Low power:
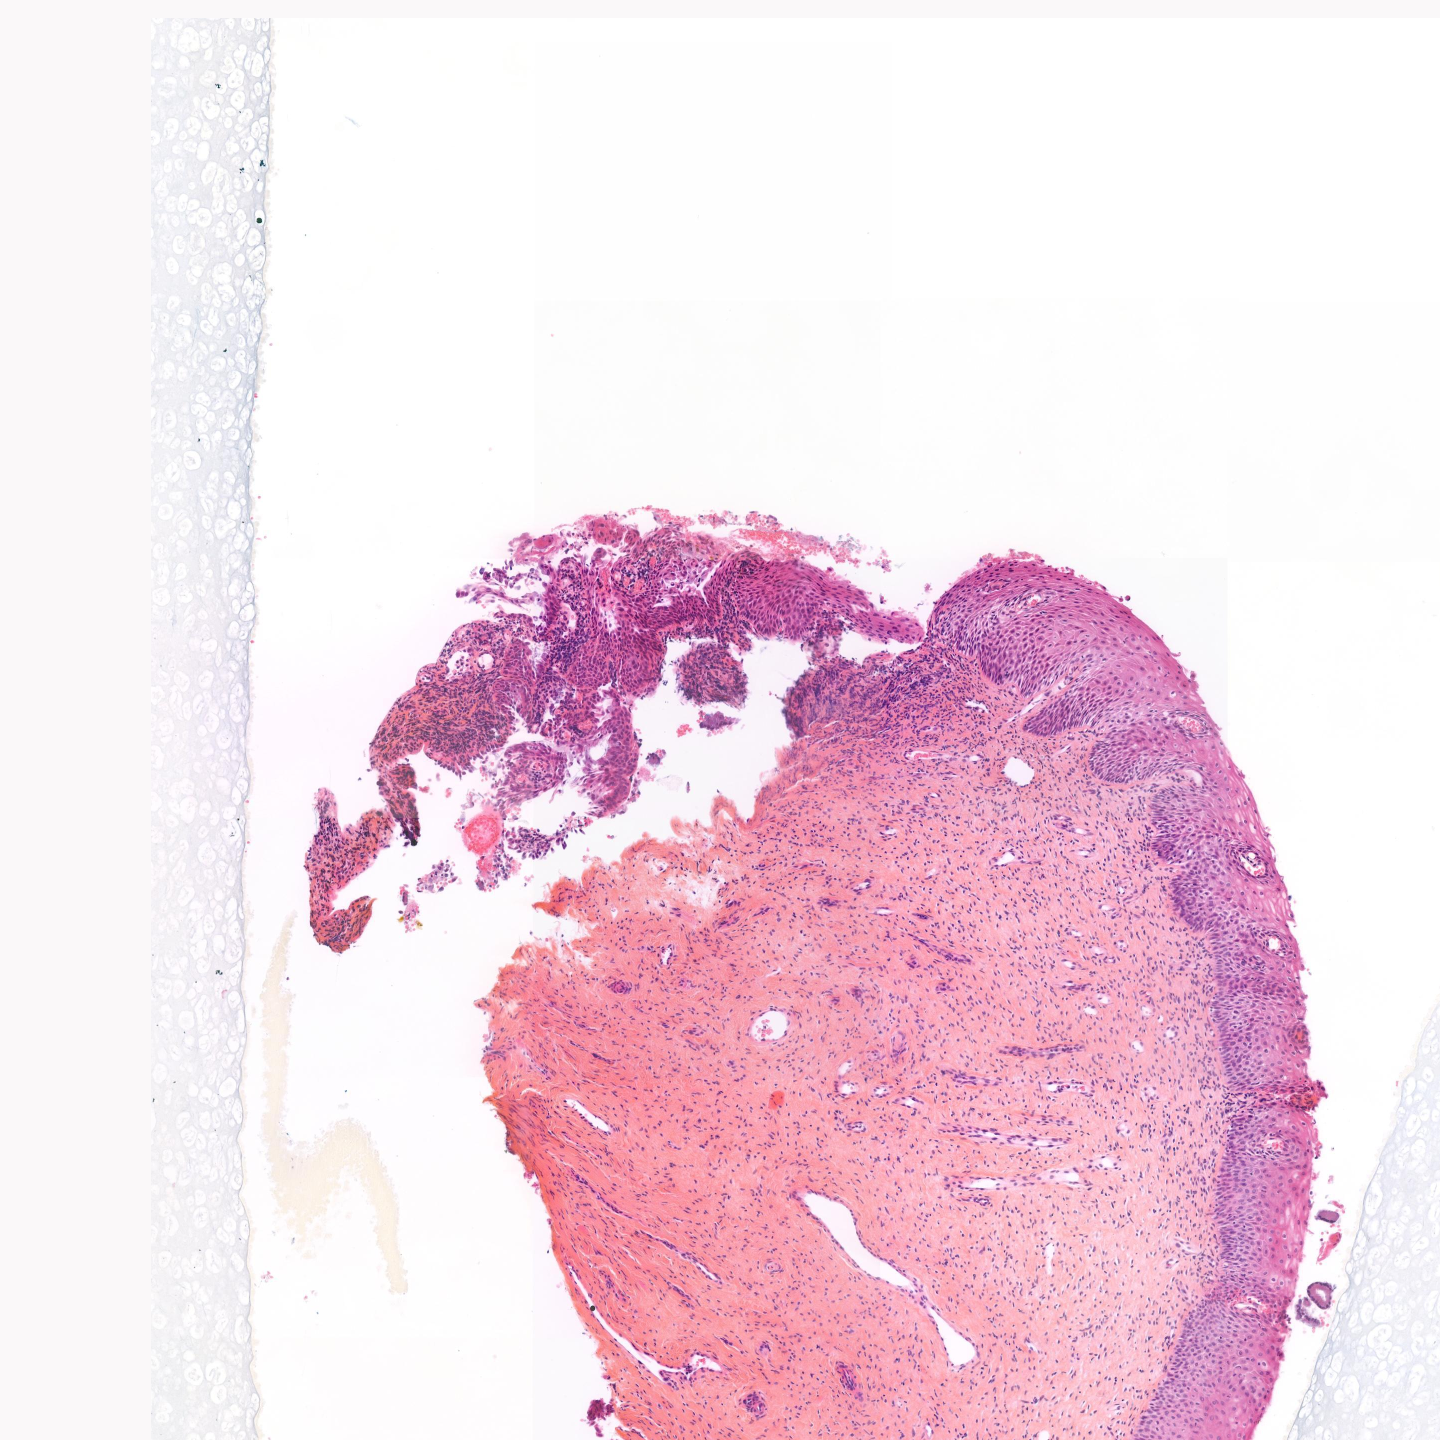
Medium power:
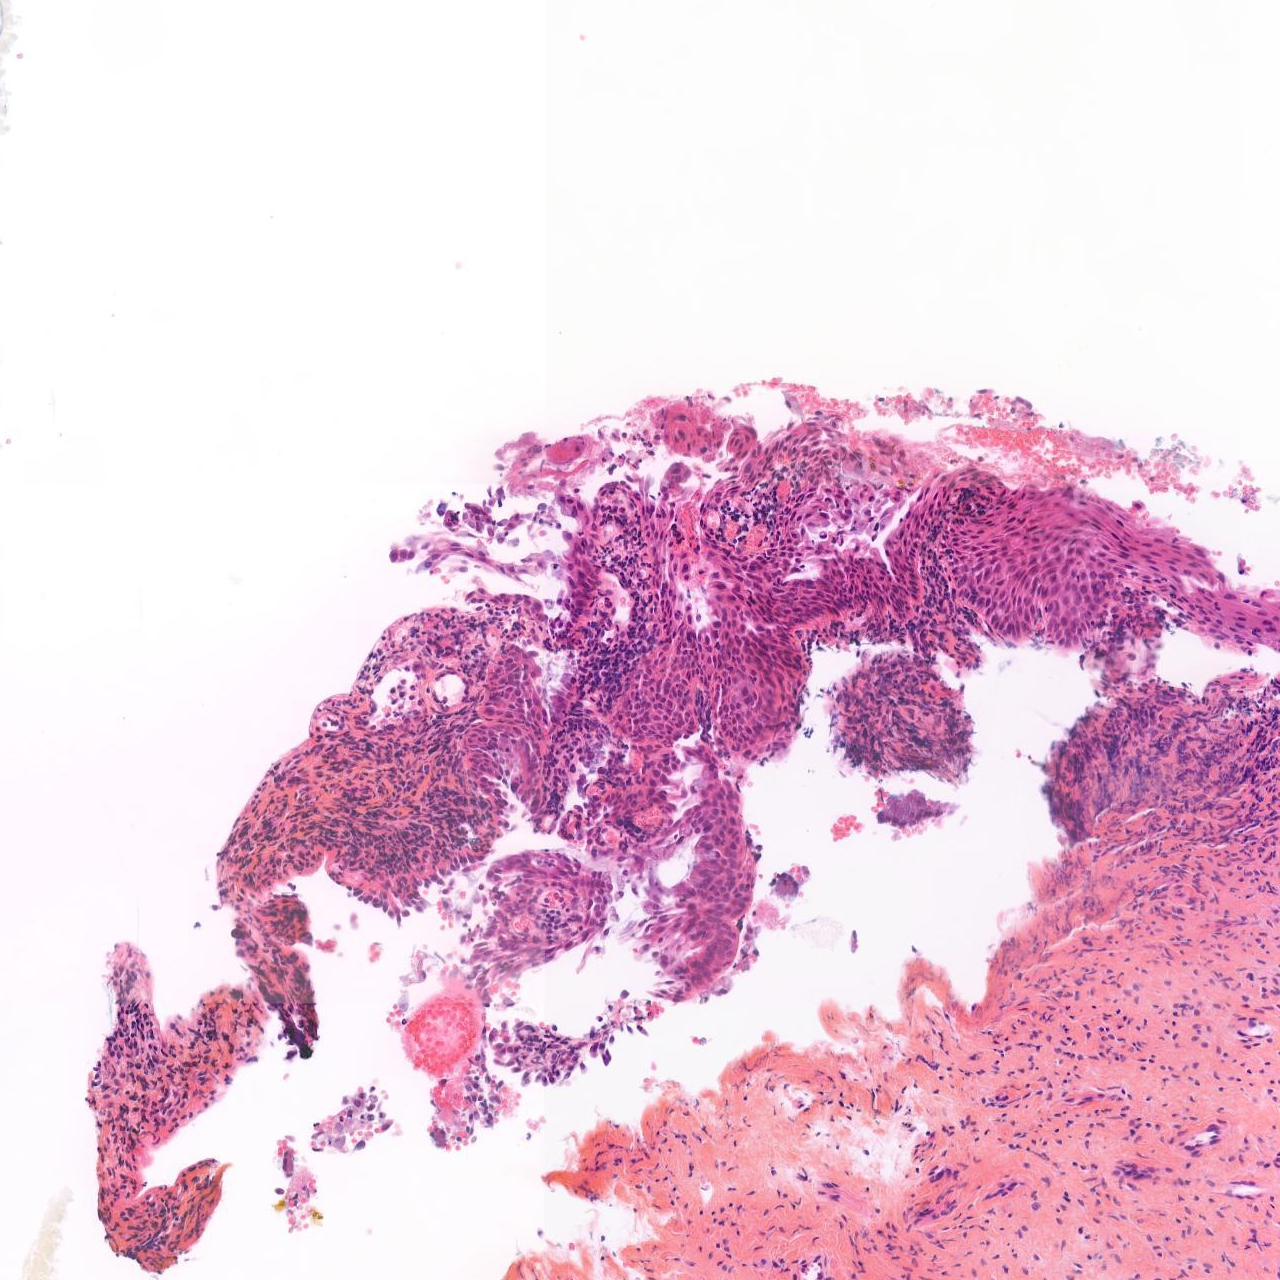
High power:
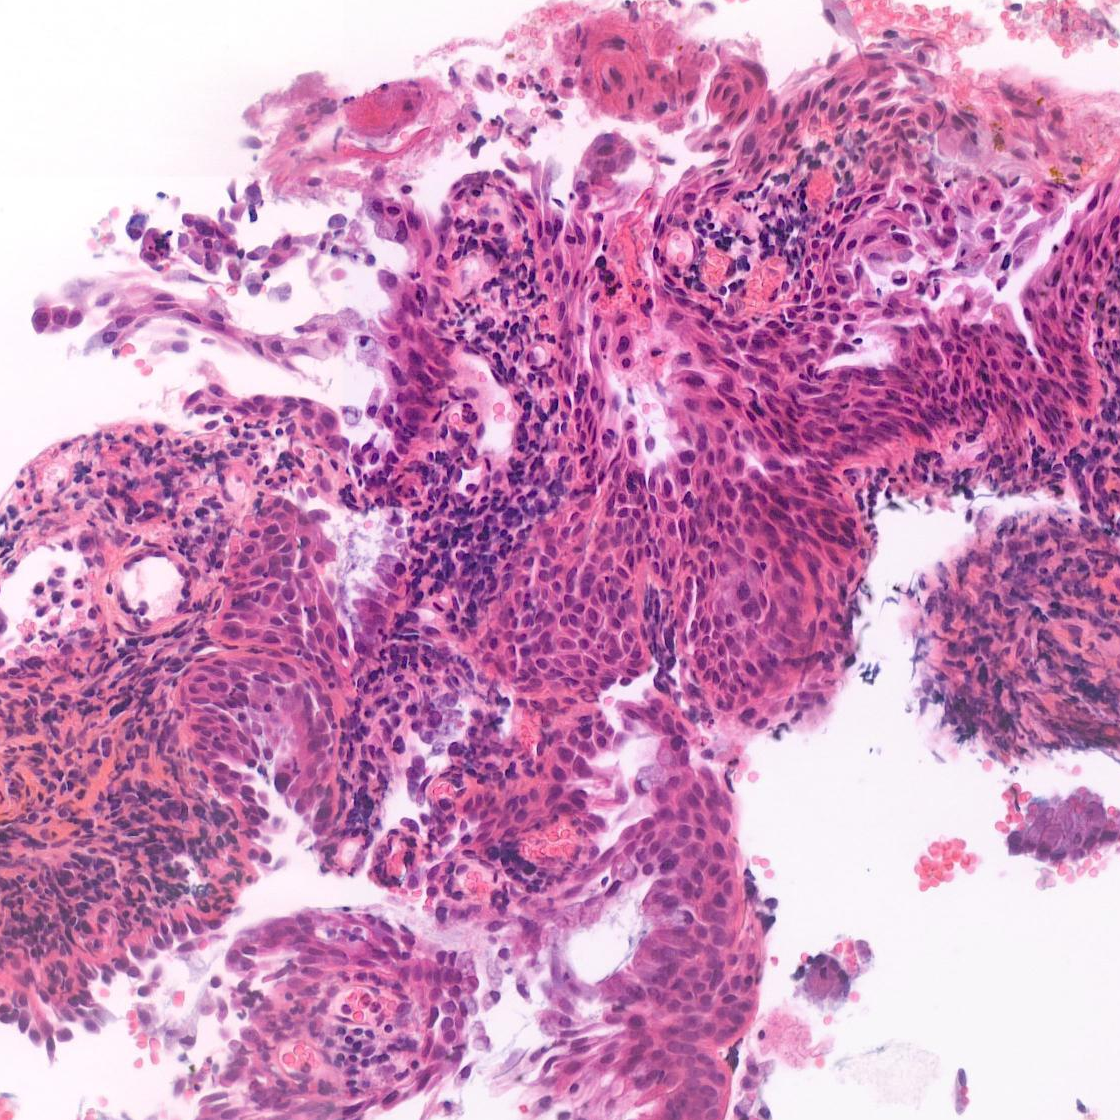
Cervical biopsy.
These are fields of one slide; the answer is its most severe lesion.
Slide grade: HSIL (high-grade squamous intraepithelial lesion).